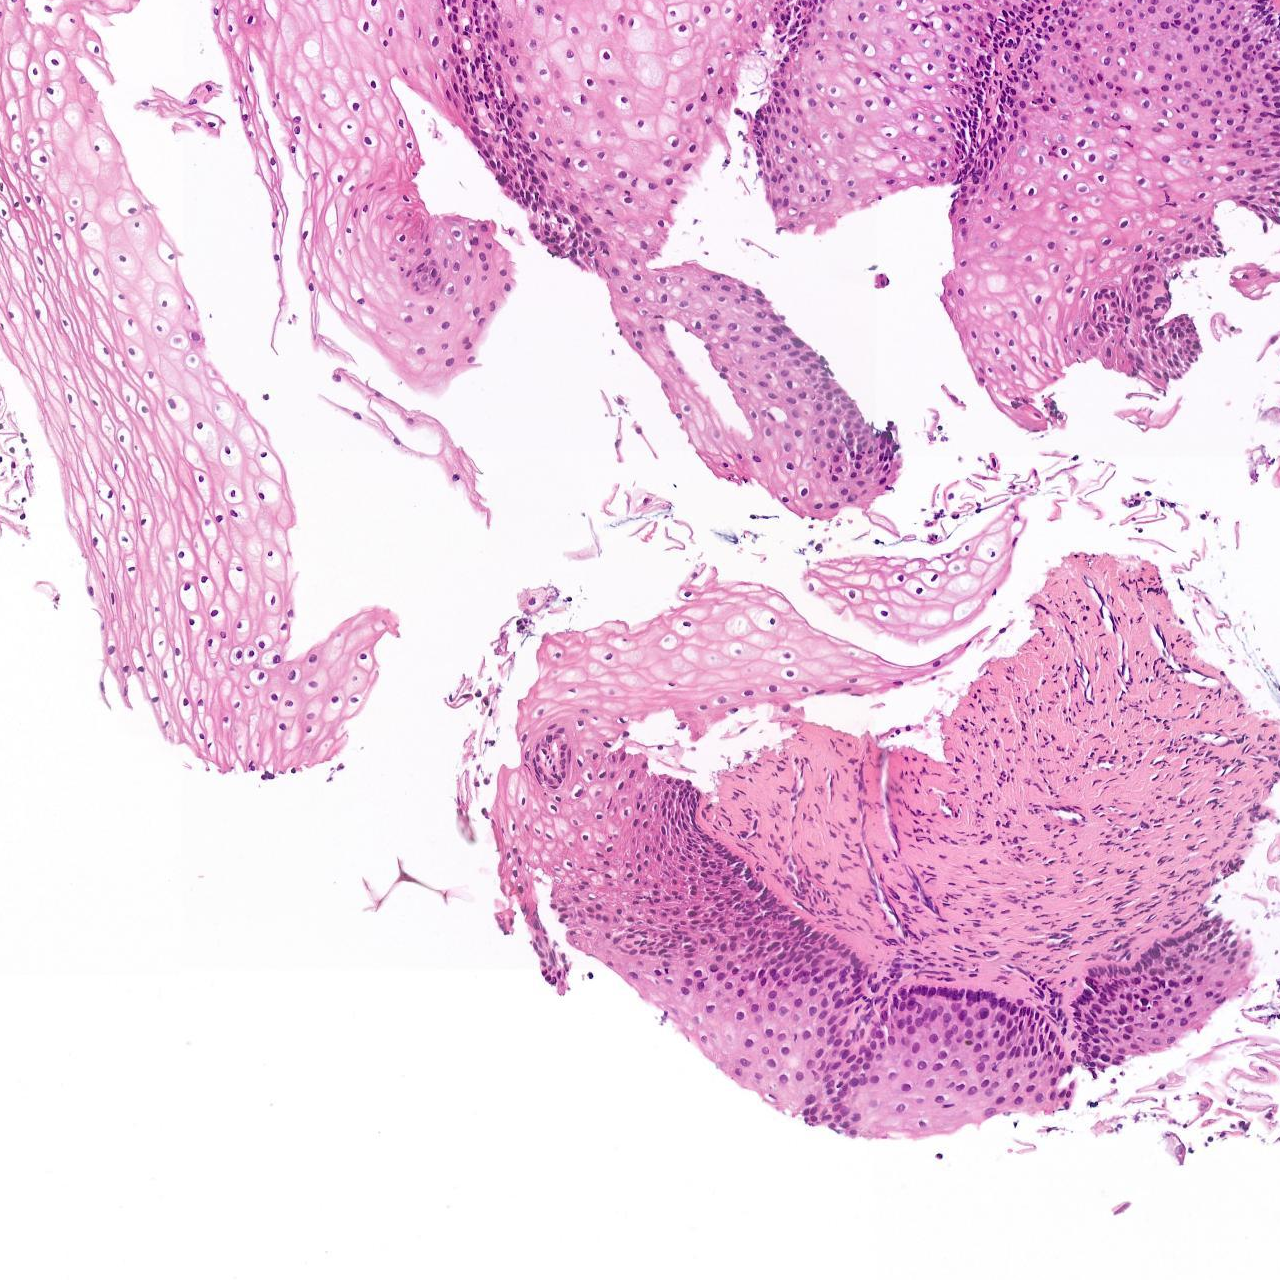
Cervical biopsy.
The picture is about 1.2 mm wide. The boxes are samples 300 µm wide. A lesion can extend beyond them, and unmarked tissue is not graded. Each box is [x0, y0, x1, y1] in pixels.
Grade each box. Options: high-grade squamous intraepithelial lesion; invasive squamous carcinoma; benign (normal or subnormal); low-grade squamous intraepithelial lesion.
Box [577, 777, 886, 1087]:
Benign (normal or subnormal).
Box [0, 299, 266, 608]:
Benign (normal or subnormal).